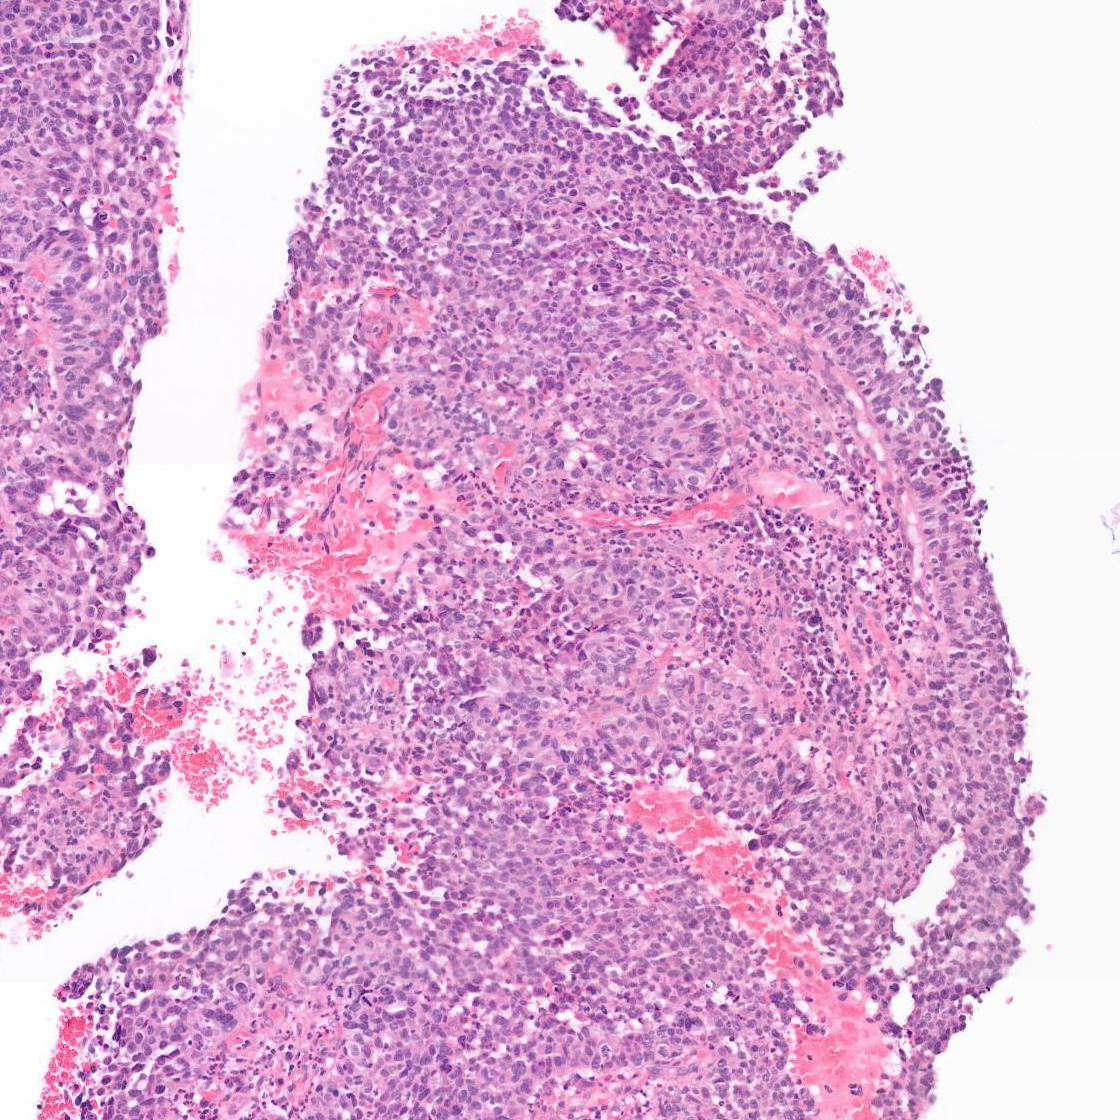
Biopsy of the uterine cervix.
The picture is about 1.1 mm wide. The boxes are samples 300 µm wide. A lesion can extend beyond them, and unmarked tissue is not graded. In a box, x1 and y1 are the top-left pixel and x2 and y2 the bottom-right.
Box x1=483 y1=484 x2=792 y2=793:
Invasive squamous carcinoma.